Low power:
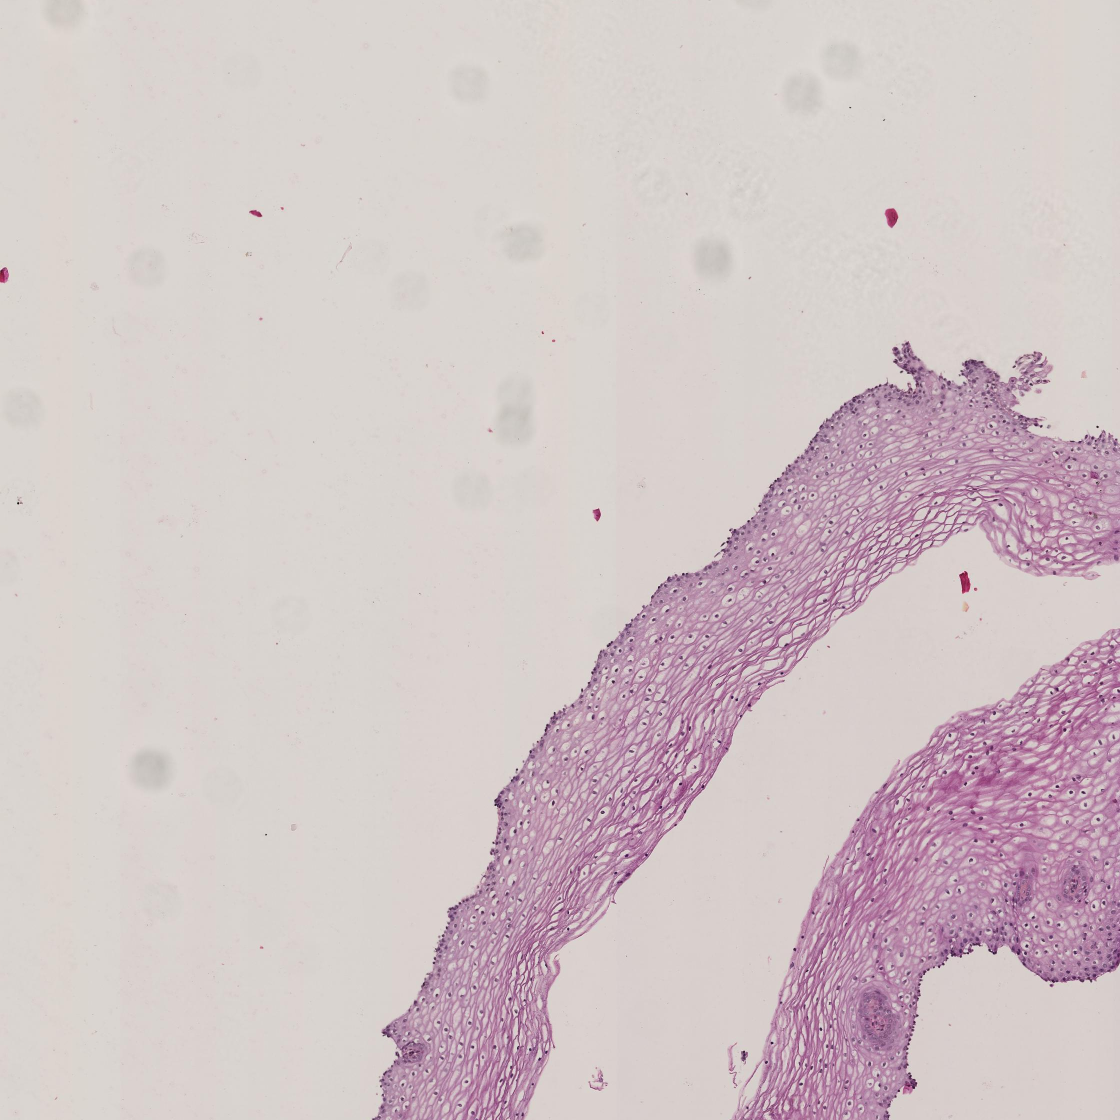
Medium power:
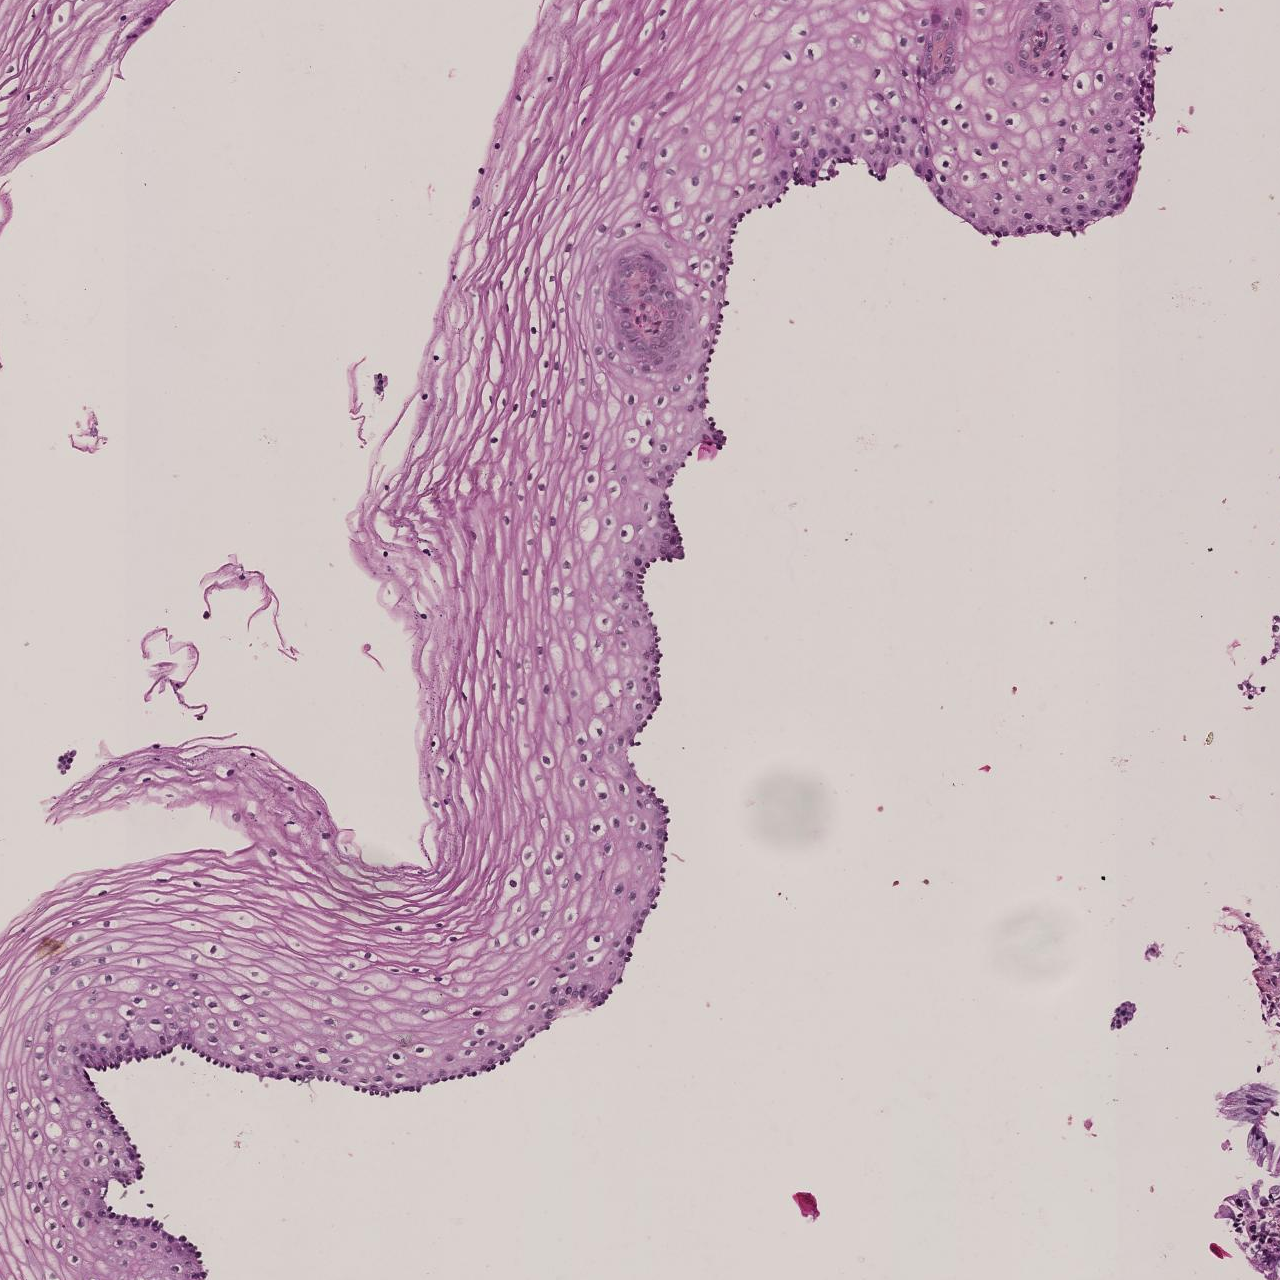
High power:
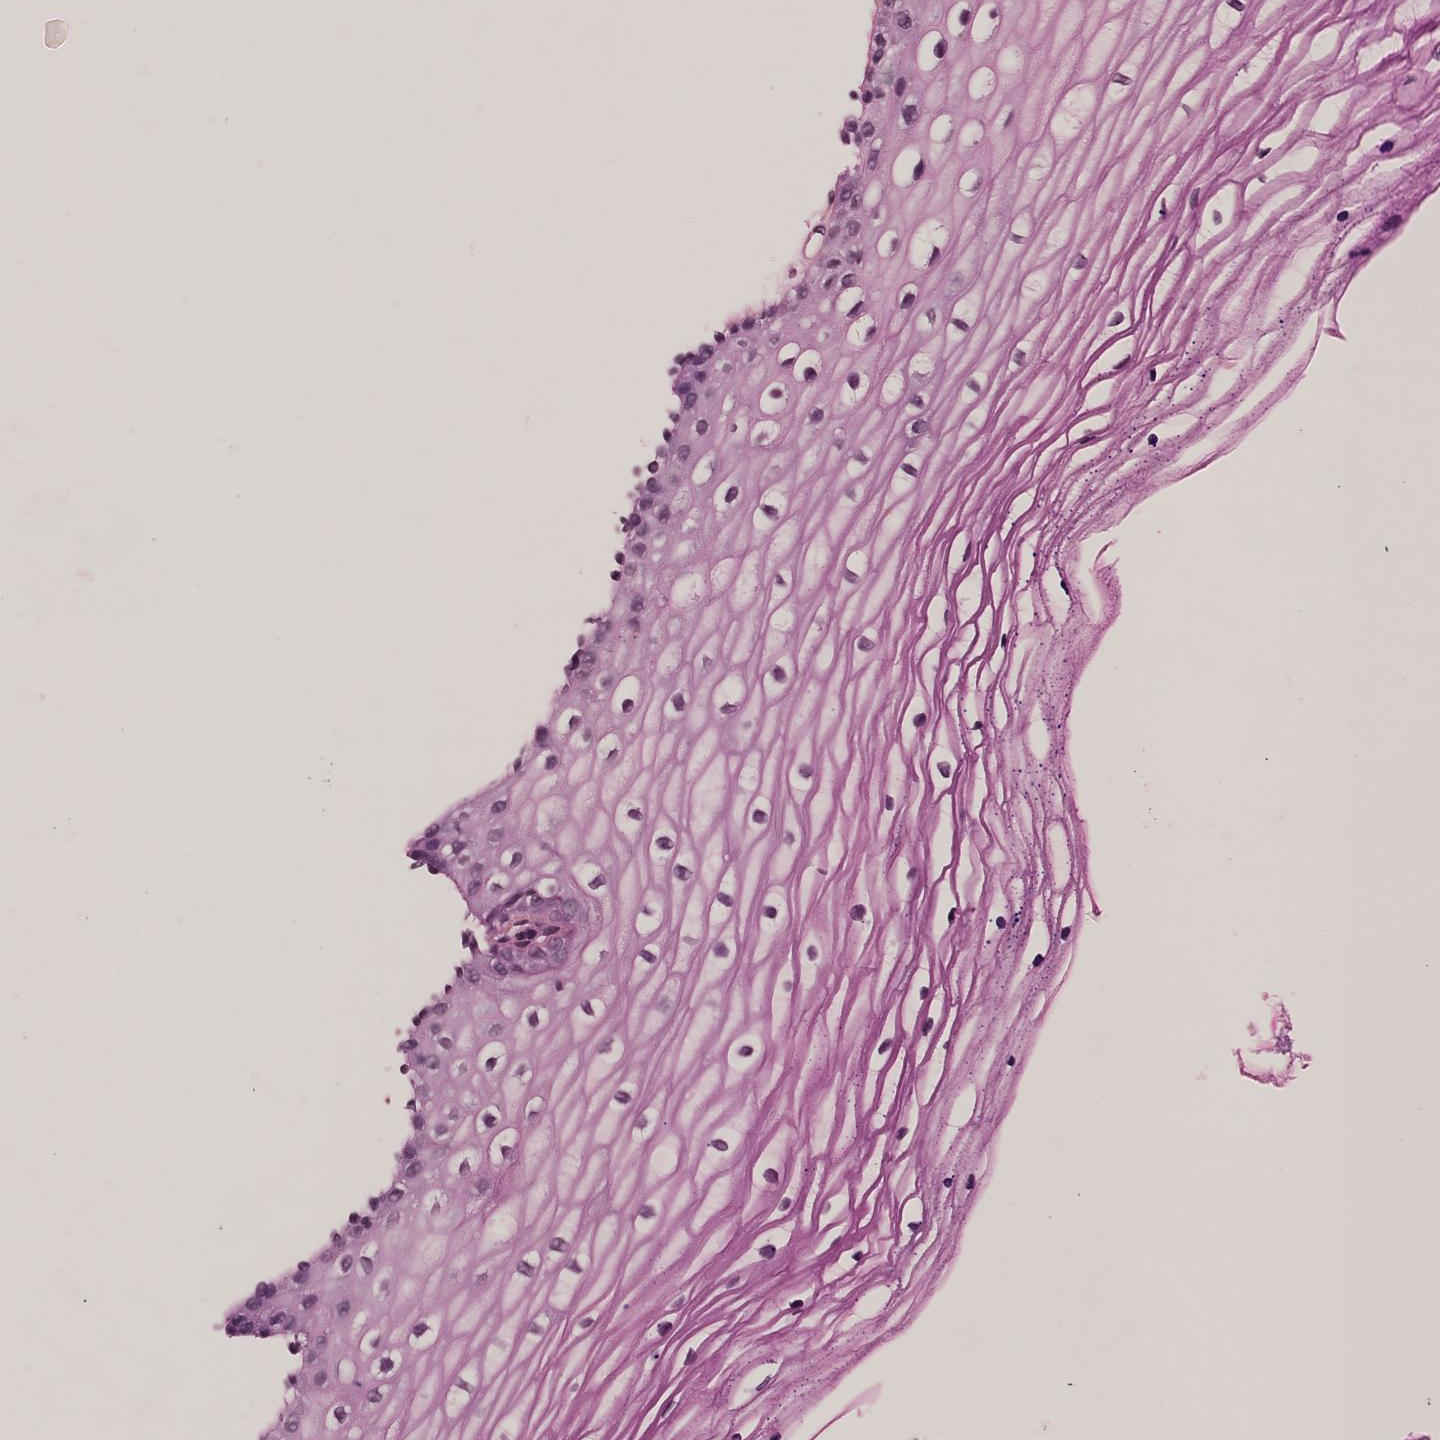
Biopsy of the uterine cervix.
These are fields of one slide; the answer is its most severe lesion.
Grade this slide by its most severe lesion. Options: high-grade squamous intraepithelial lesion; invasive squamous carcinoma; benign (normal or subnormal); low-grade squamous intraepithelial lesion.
Benign (normal or subnormal).